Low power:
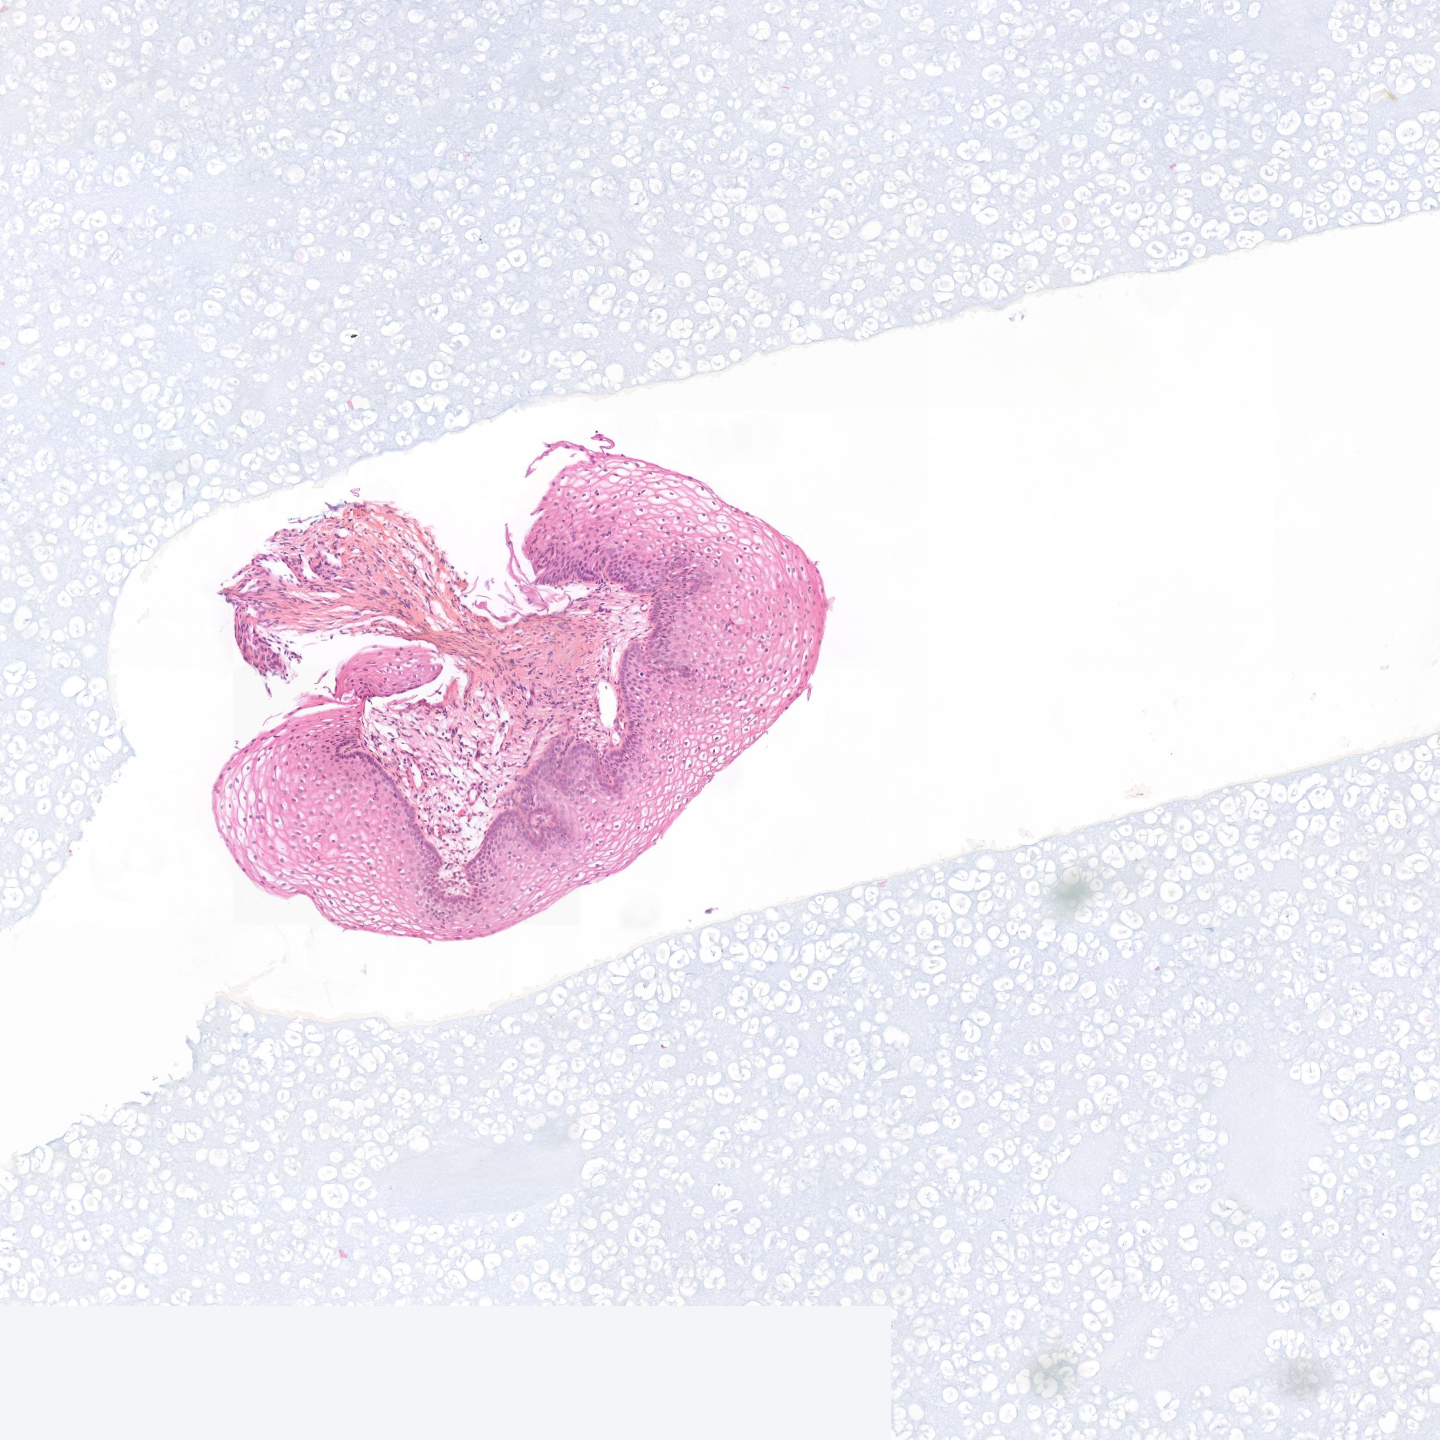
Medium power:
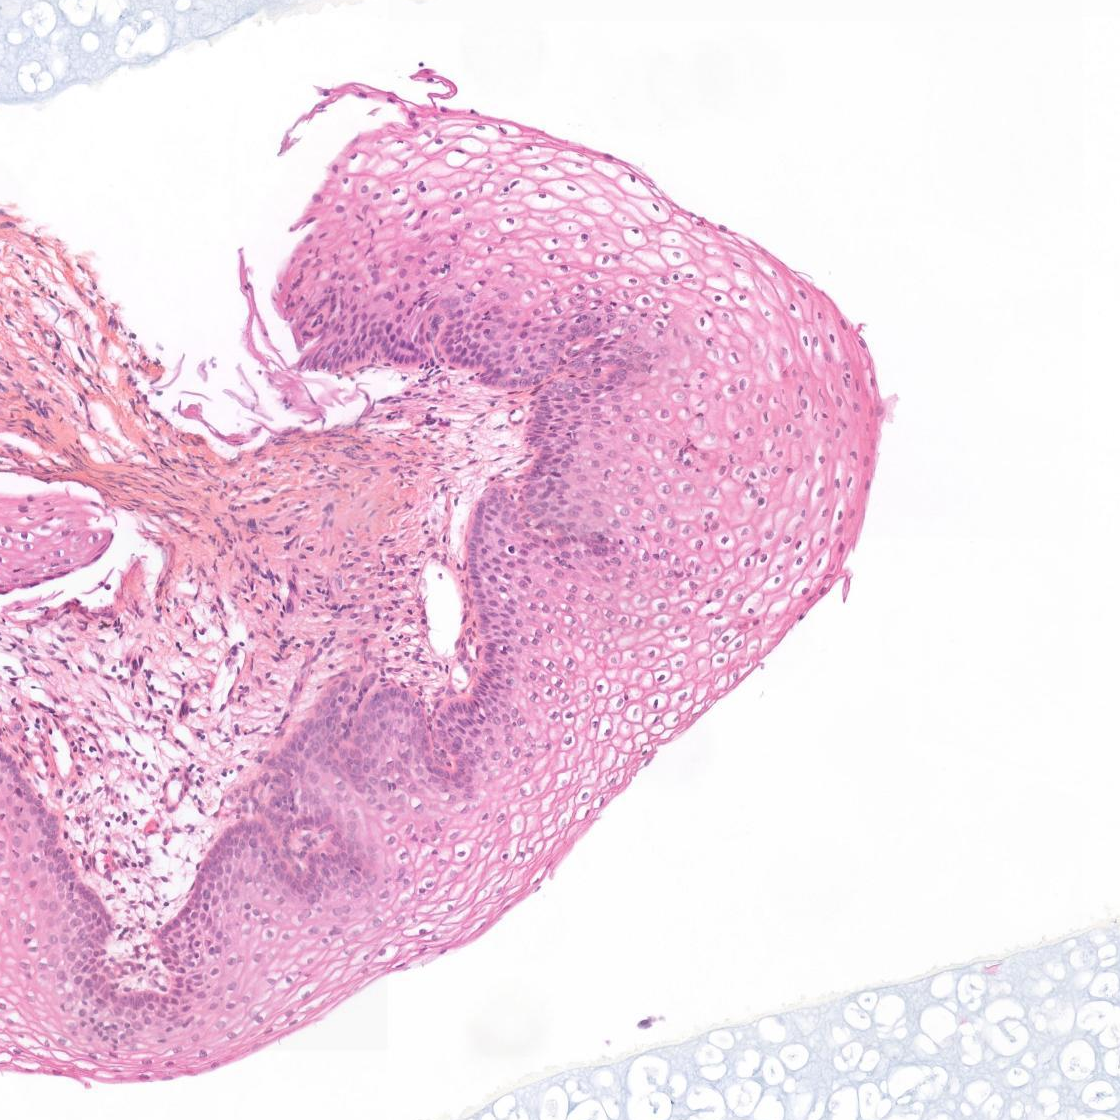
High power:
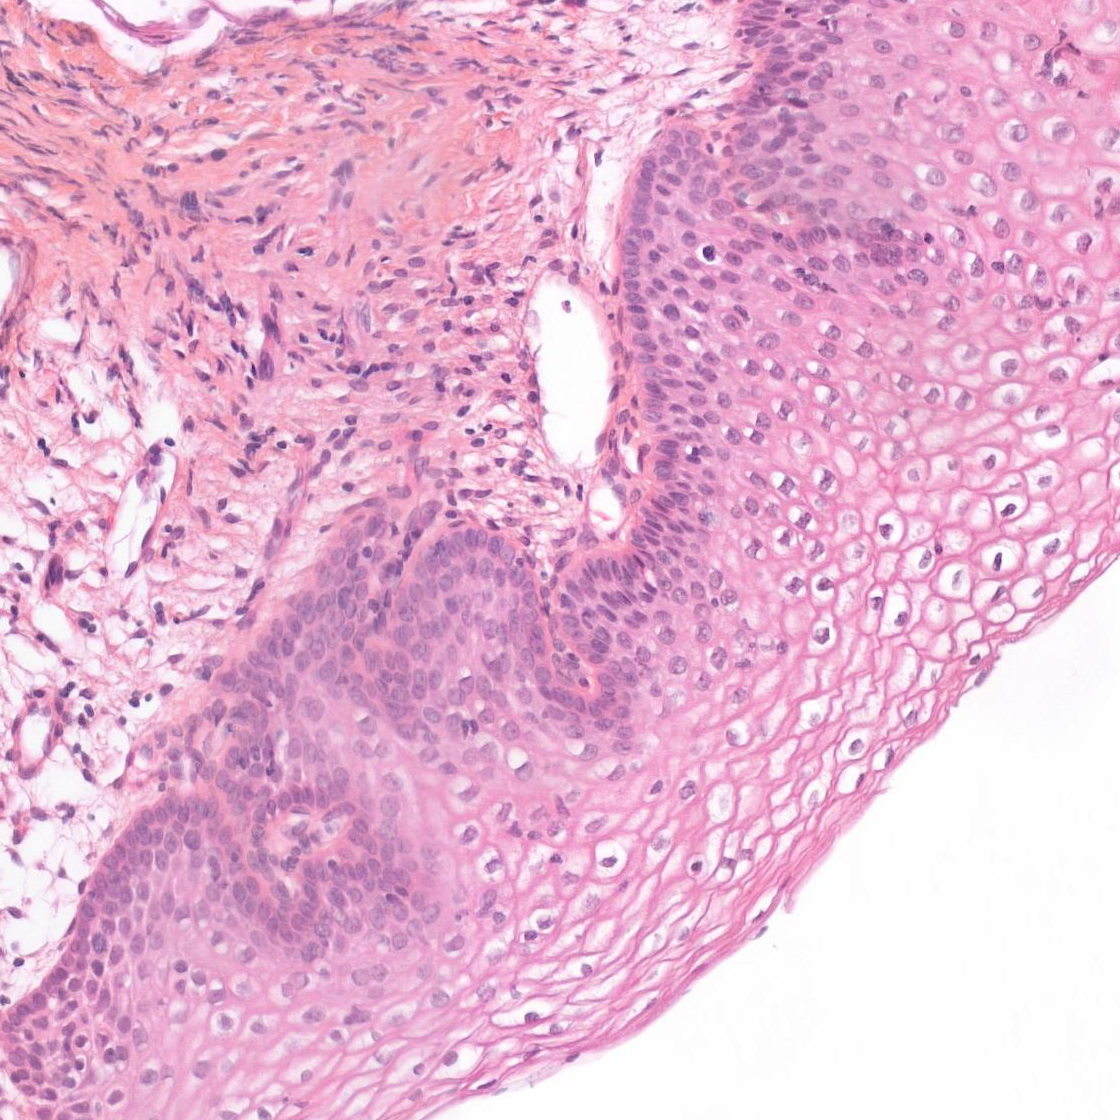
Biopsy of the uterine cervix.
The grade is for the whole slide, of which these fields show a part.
Most severe finding on the slide: benign.